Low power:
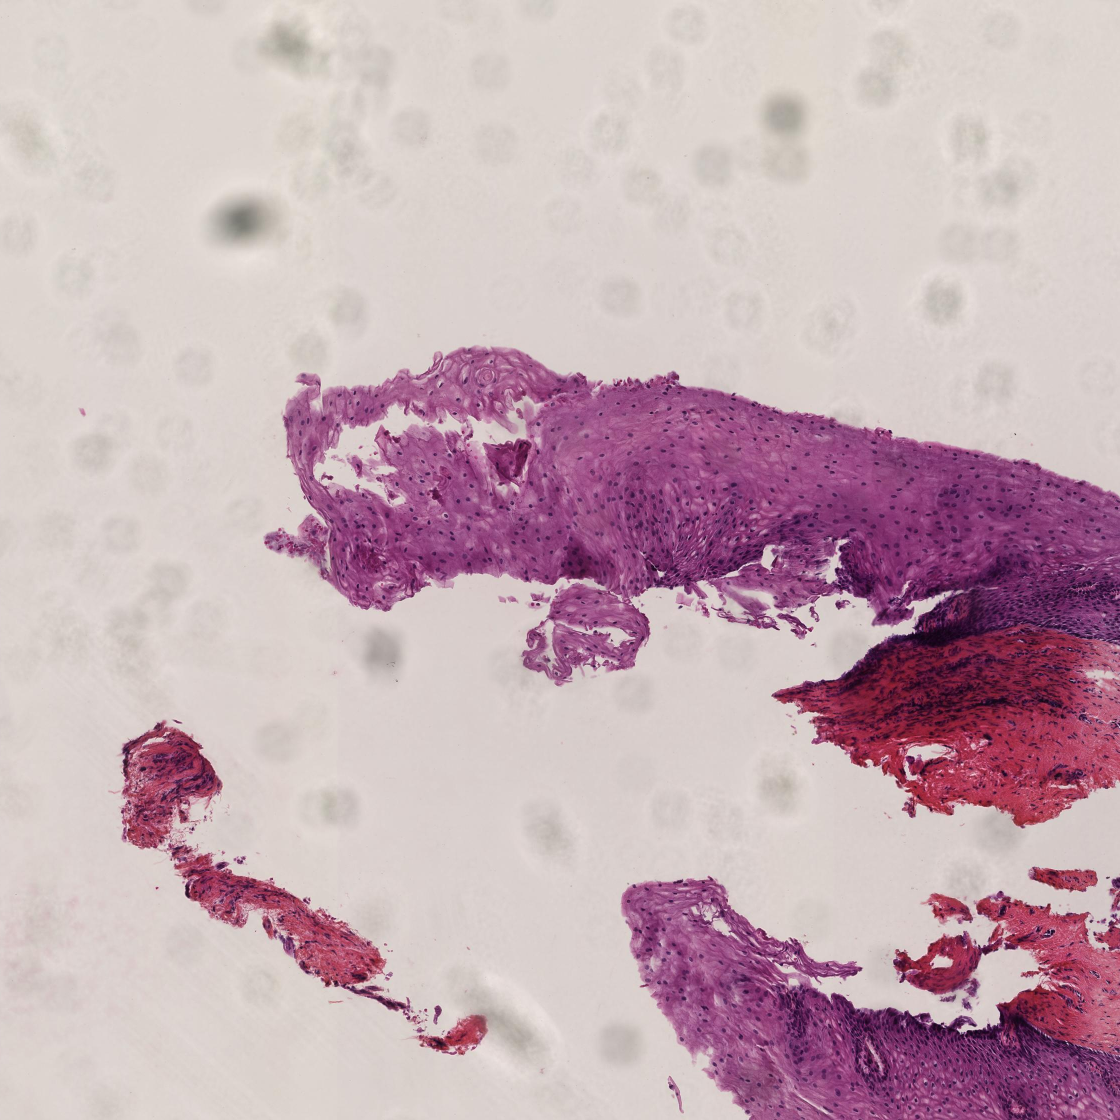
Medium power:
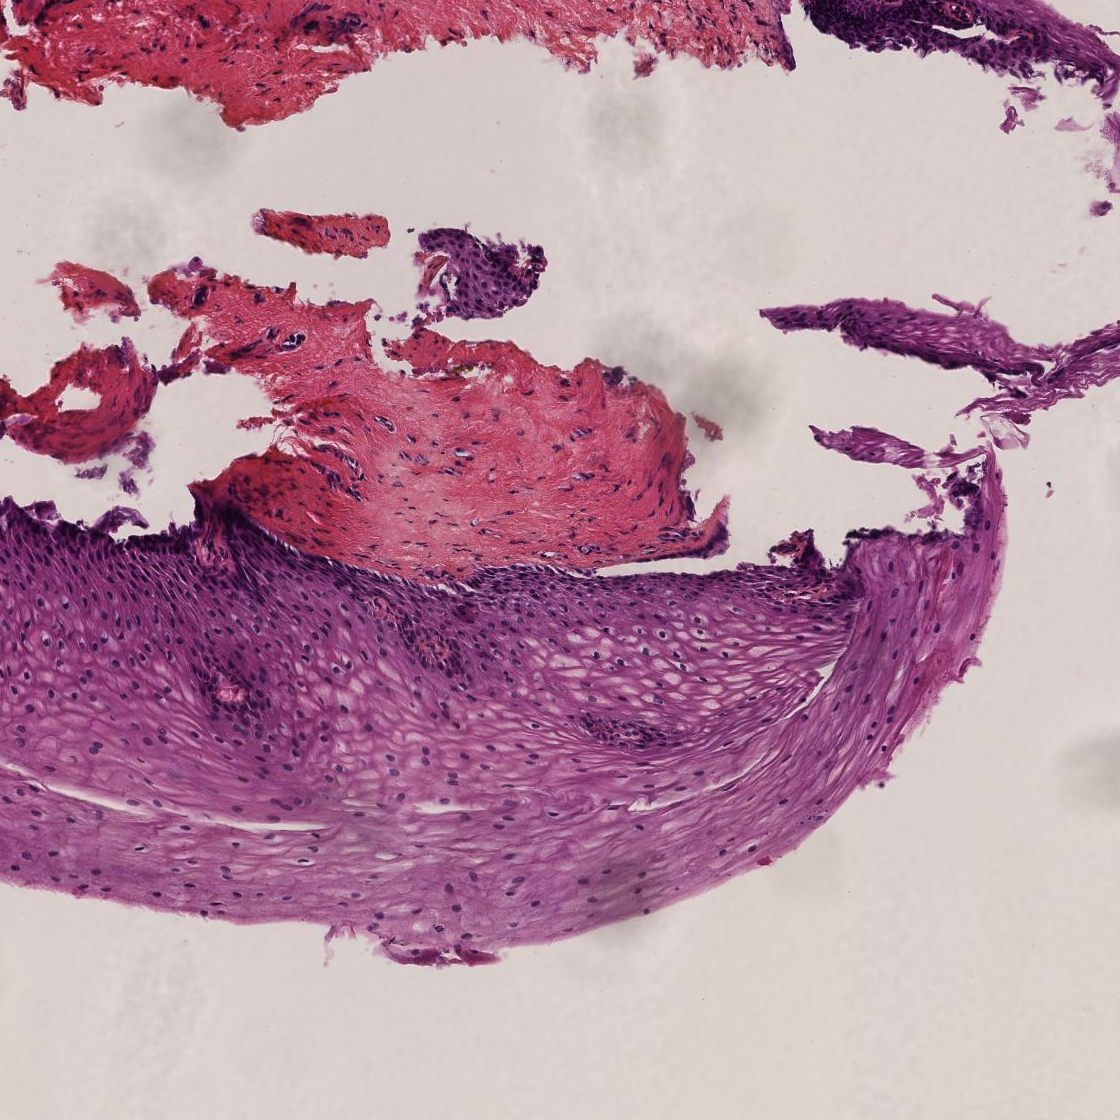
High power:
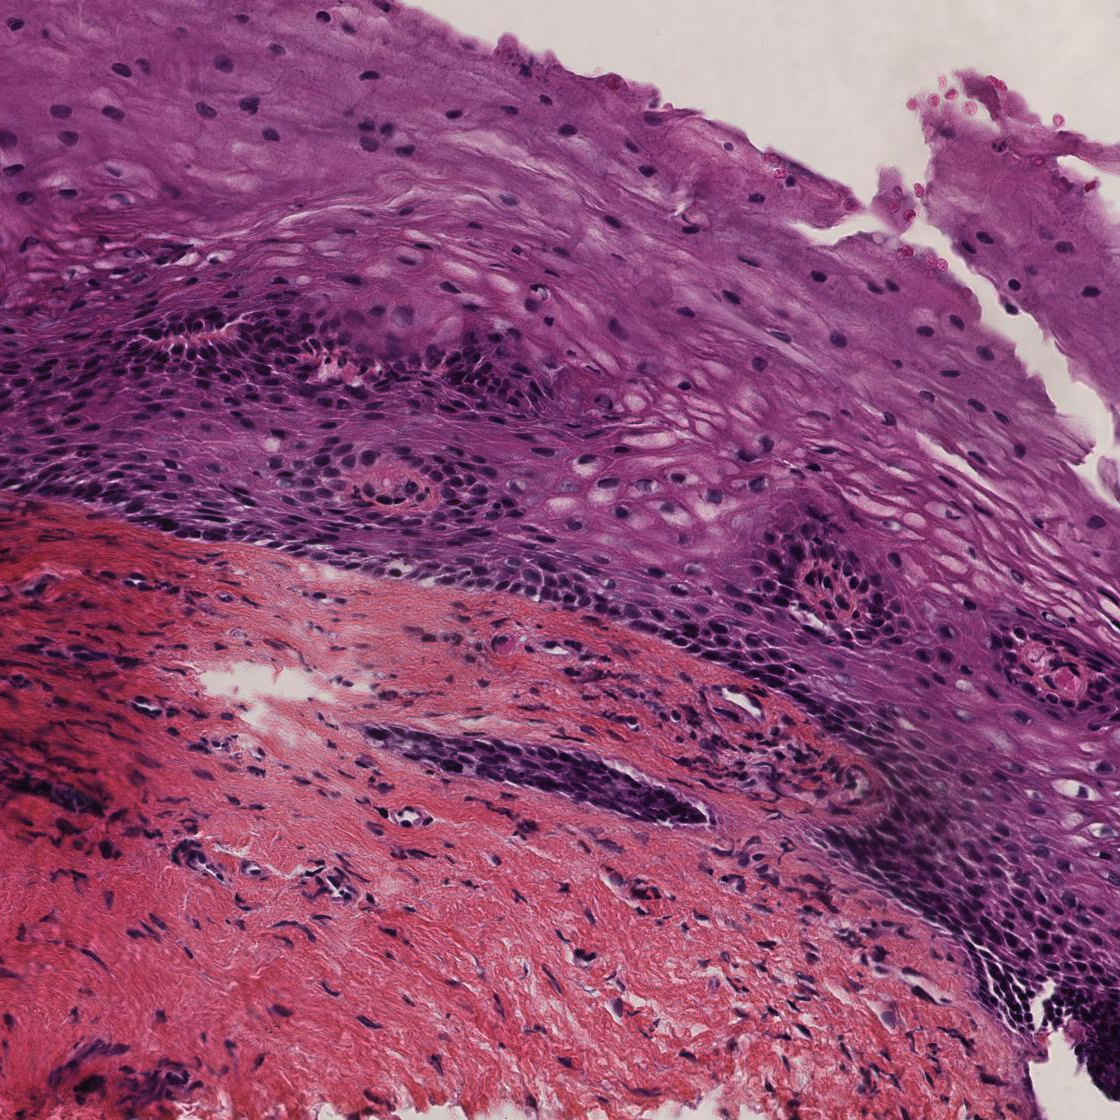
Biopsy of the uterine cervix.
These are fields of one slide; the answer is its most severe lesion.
Slide grade: benign.